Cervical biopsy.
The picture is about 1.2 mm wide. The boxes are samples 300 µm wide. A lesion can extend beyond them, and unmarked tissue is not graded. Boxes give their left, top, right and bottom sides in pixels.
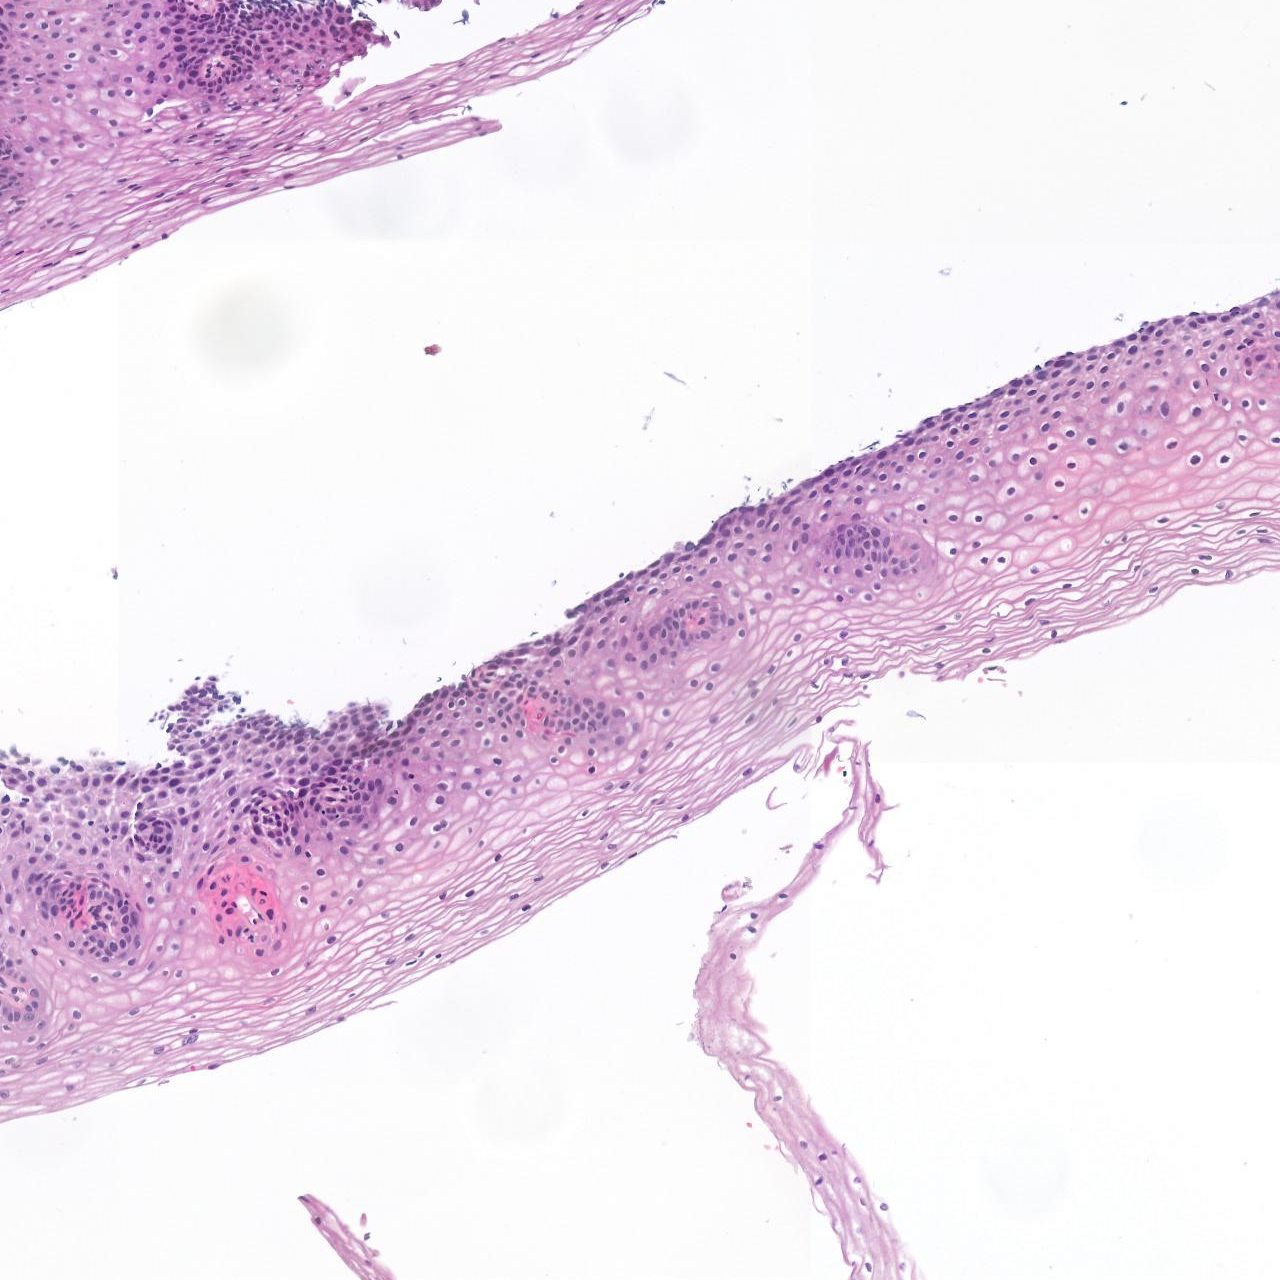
Benign (normal or subnormal): left=964, top=255, right=1273, bottom=564; left=308, top=562, right=617, bottom=871